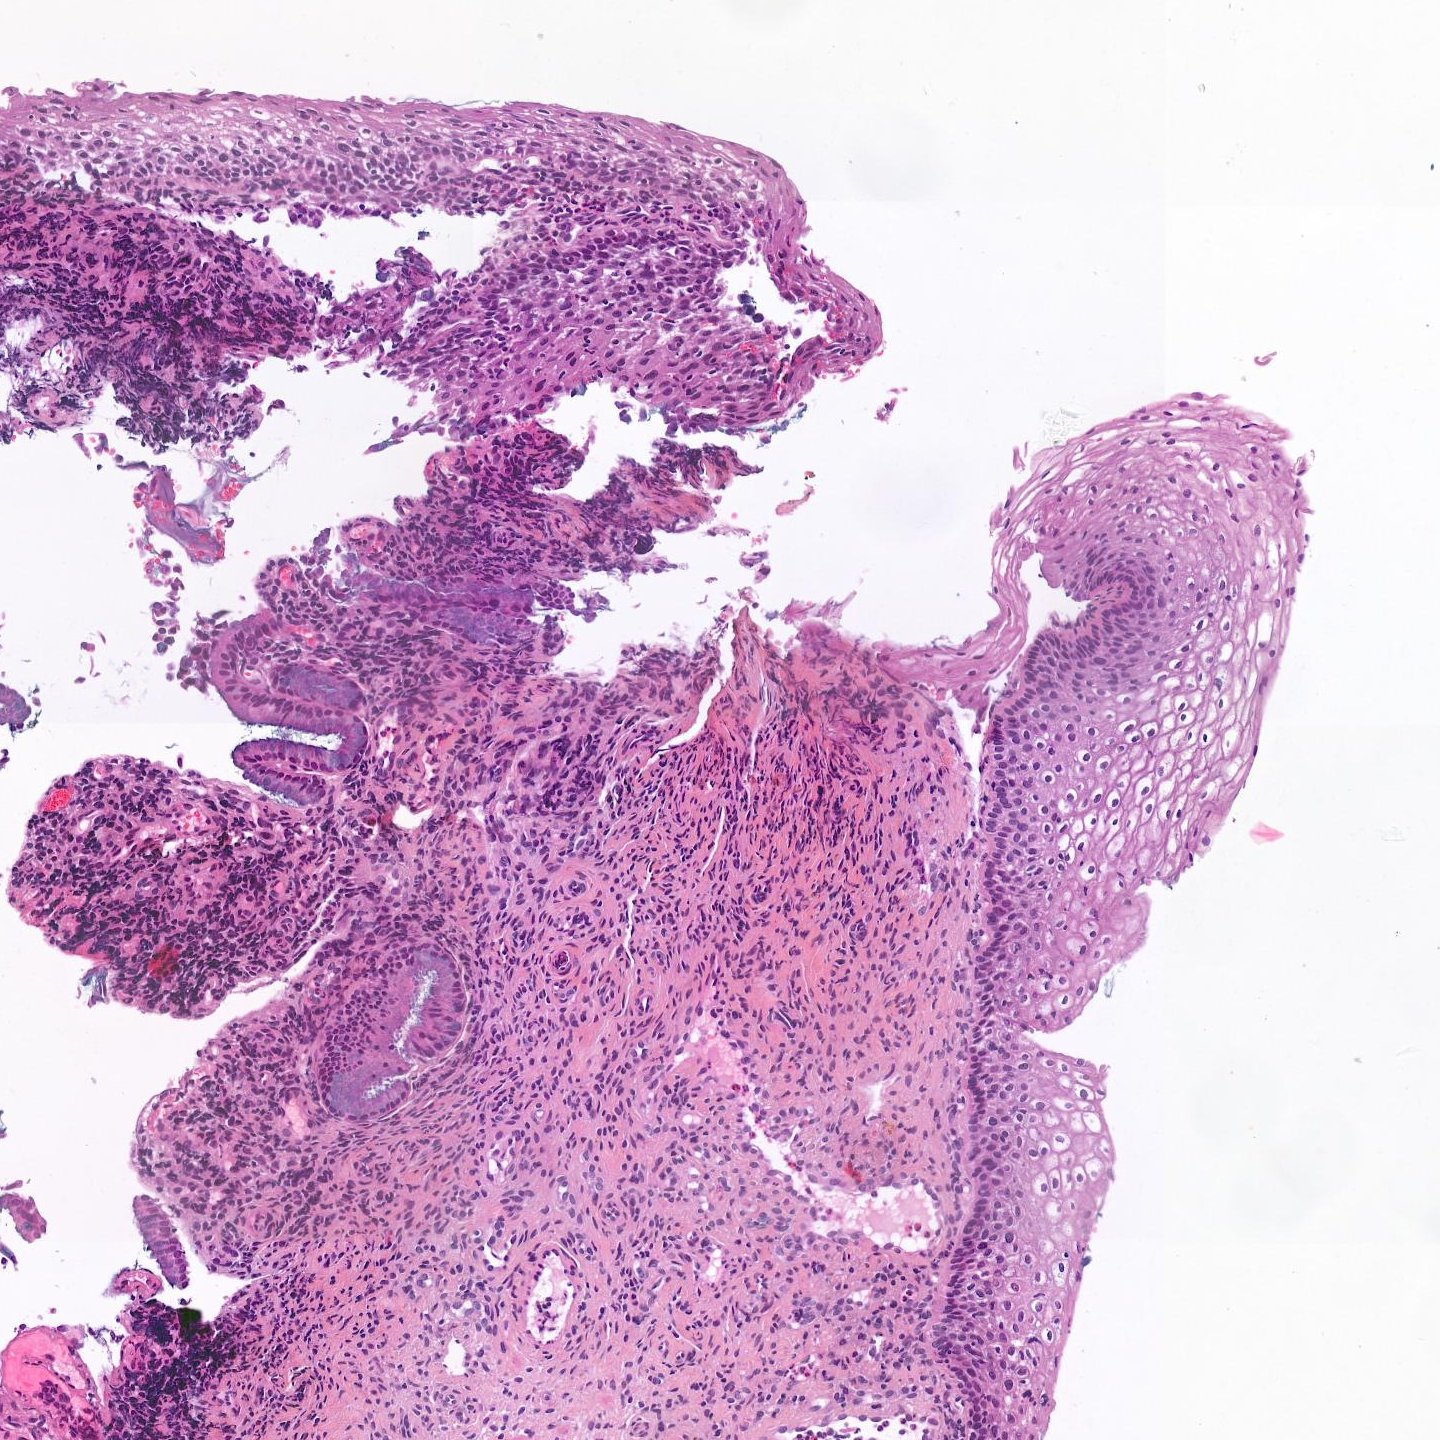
Cervical biopsy.
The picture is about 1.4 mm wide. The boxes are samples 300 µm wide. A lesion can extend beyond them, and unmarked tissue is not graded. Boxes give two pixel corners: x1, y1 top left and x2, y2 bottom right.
Benign: x1=932 y1=685 x2=1241 y2=994